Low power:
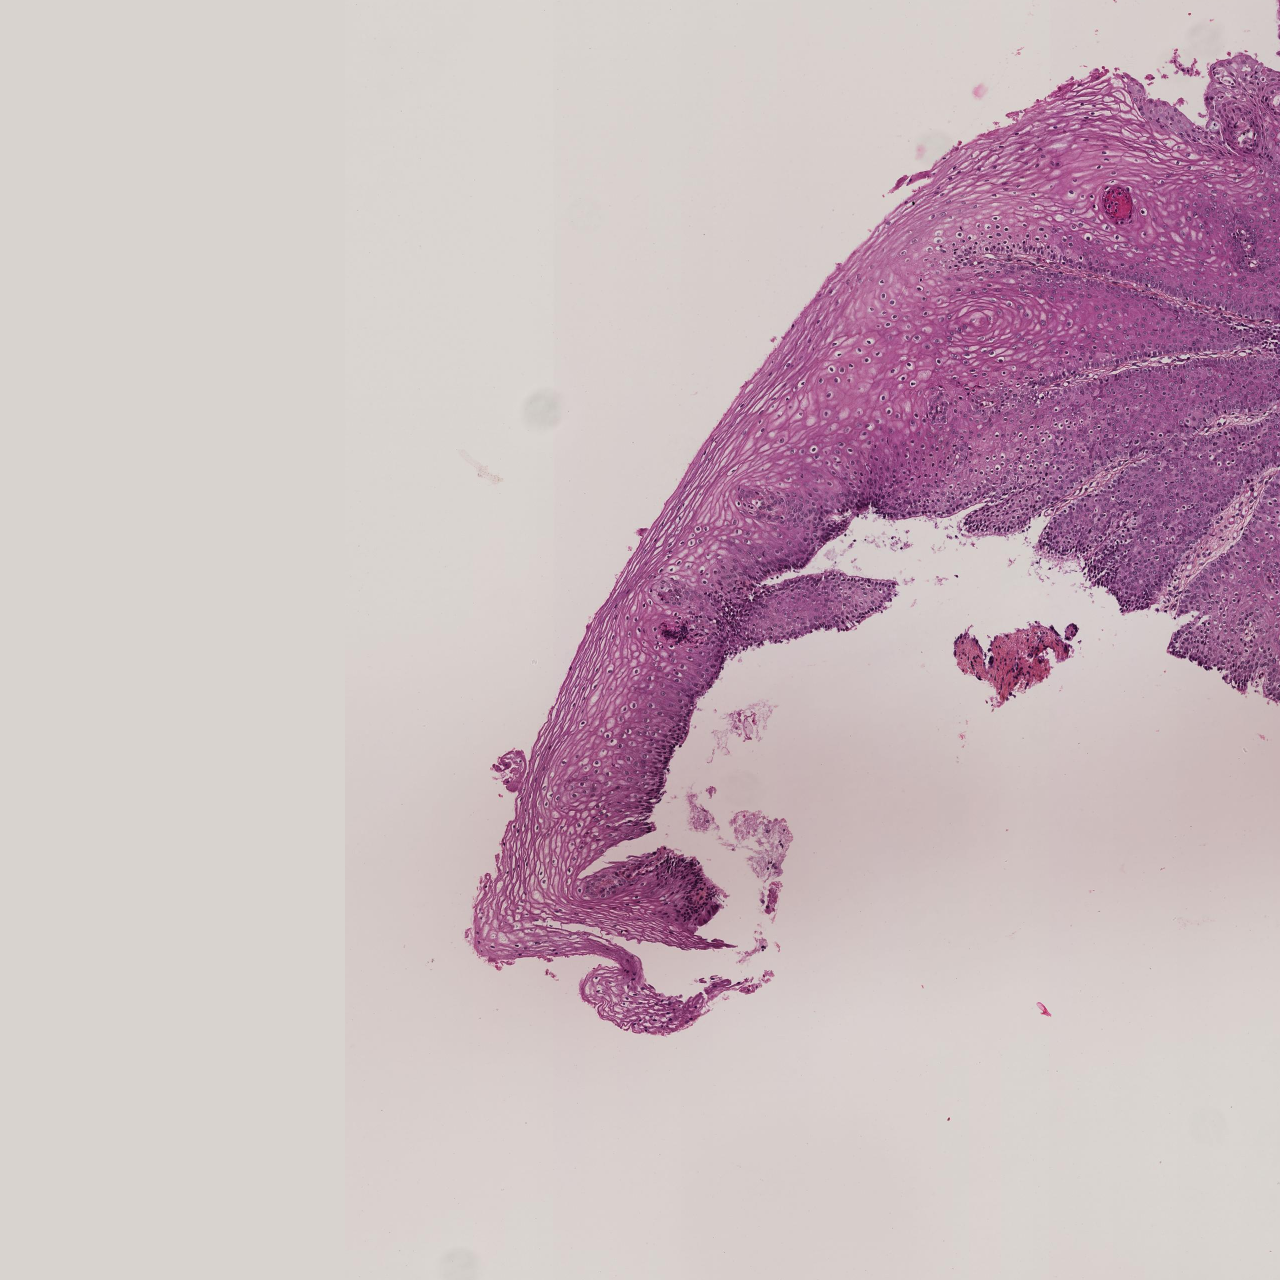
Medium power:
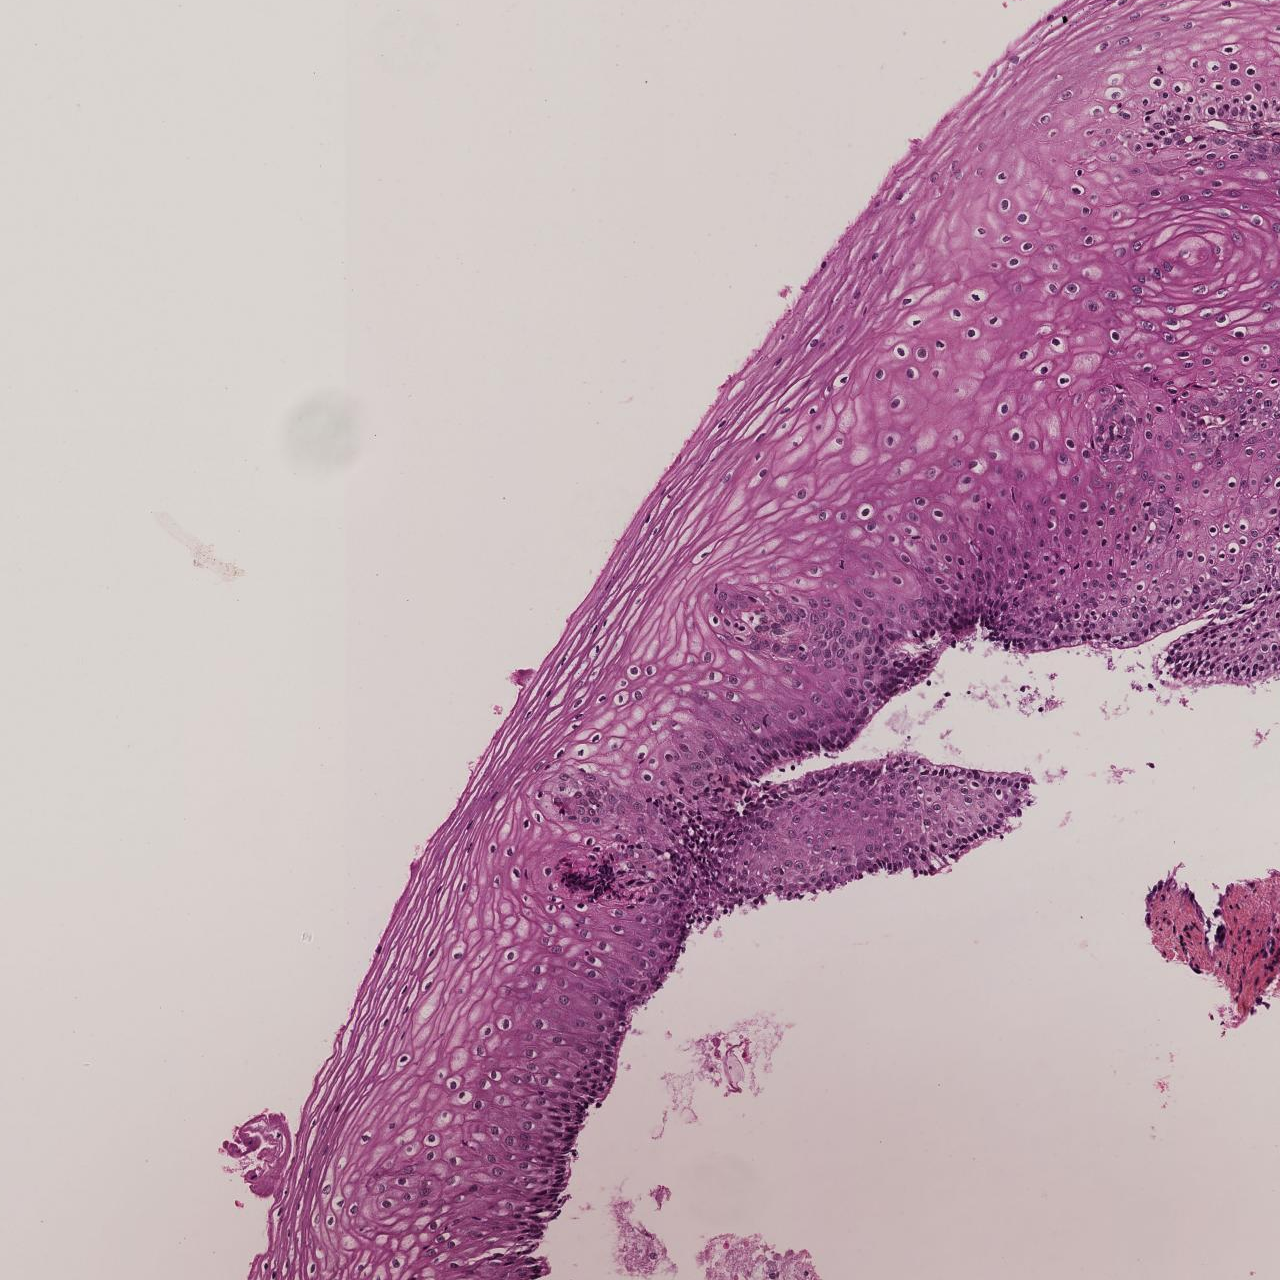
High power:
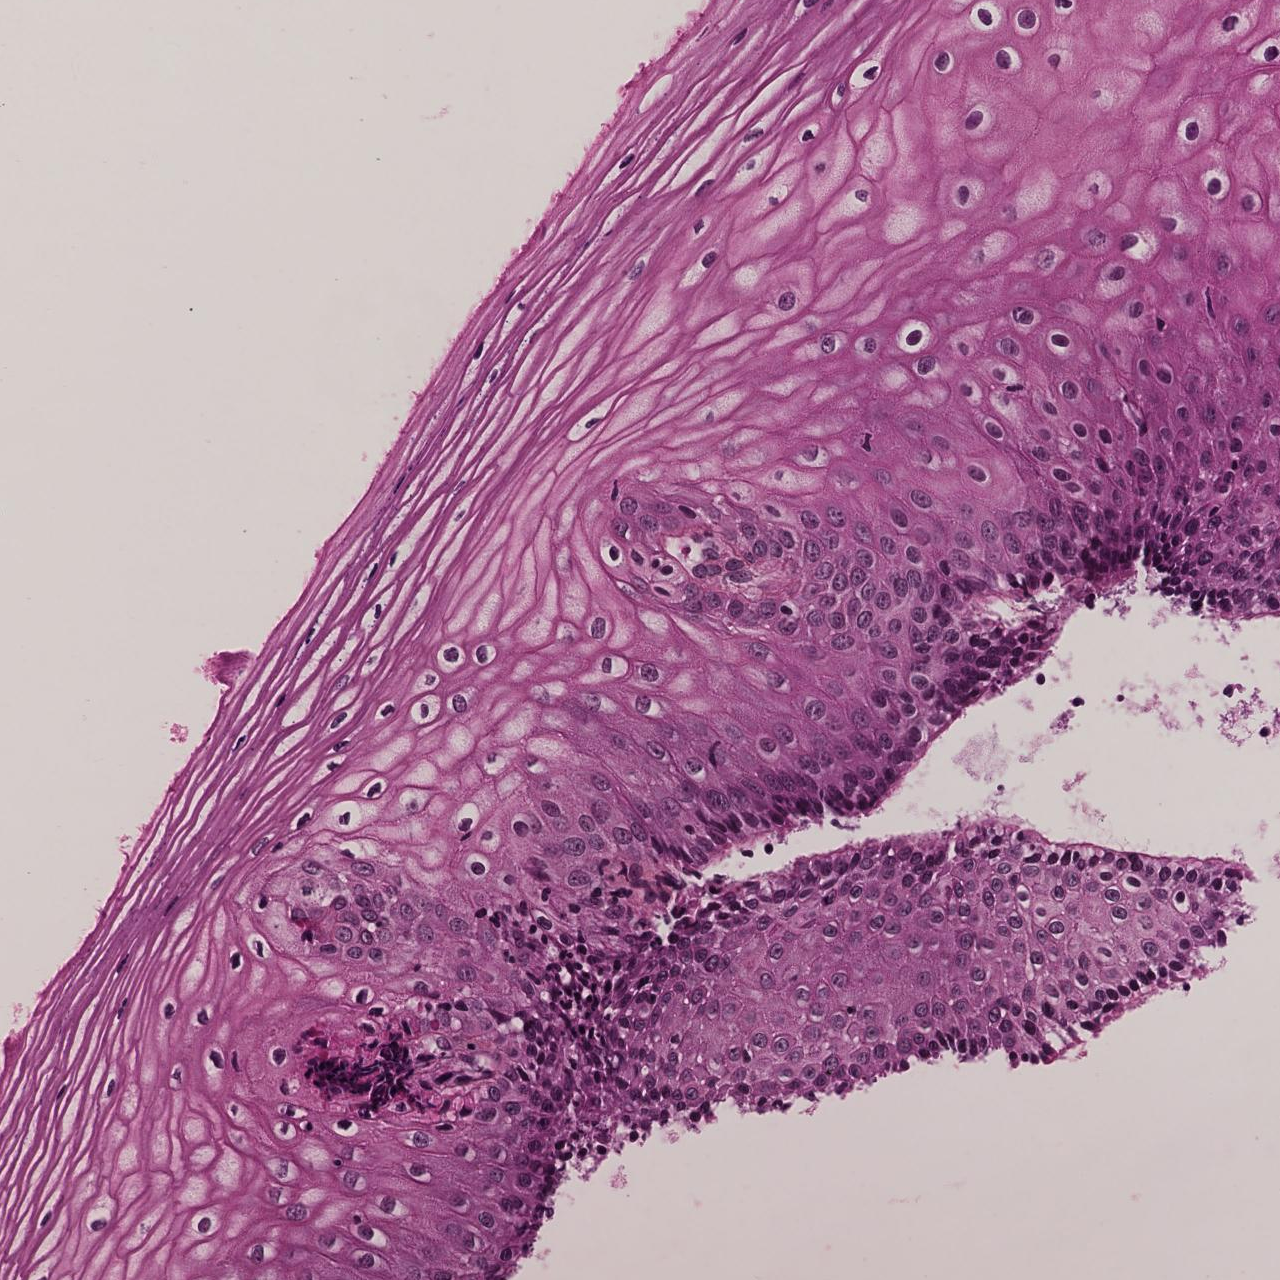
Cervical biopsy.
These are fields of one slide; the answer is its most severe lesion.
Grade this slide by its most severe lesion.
Benign (normal or subnormal).